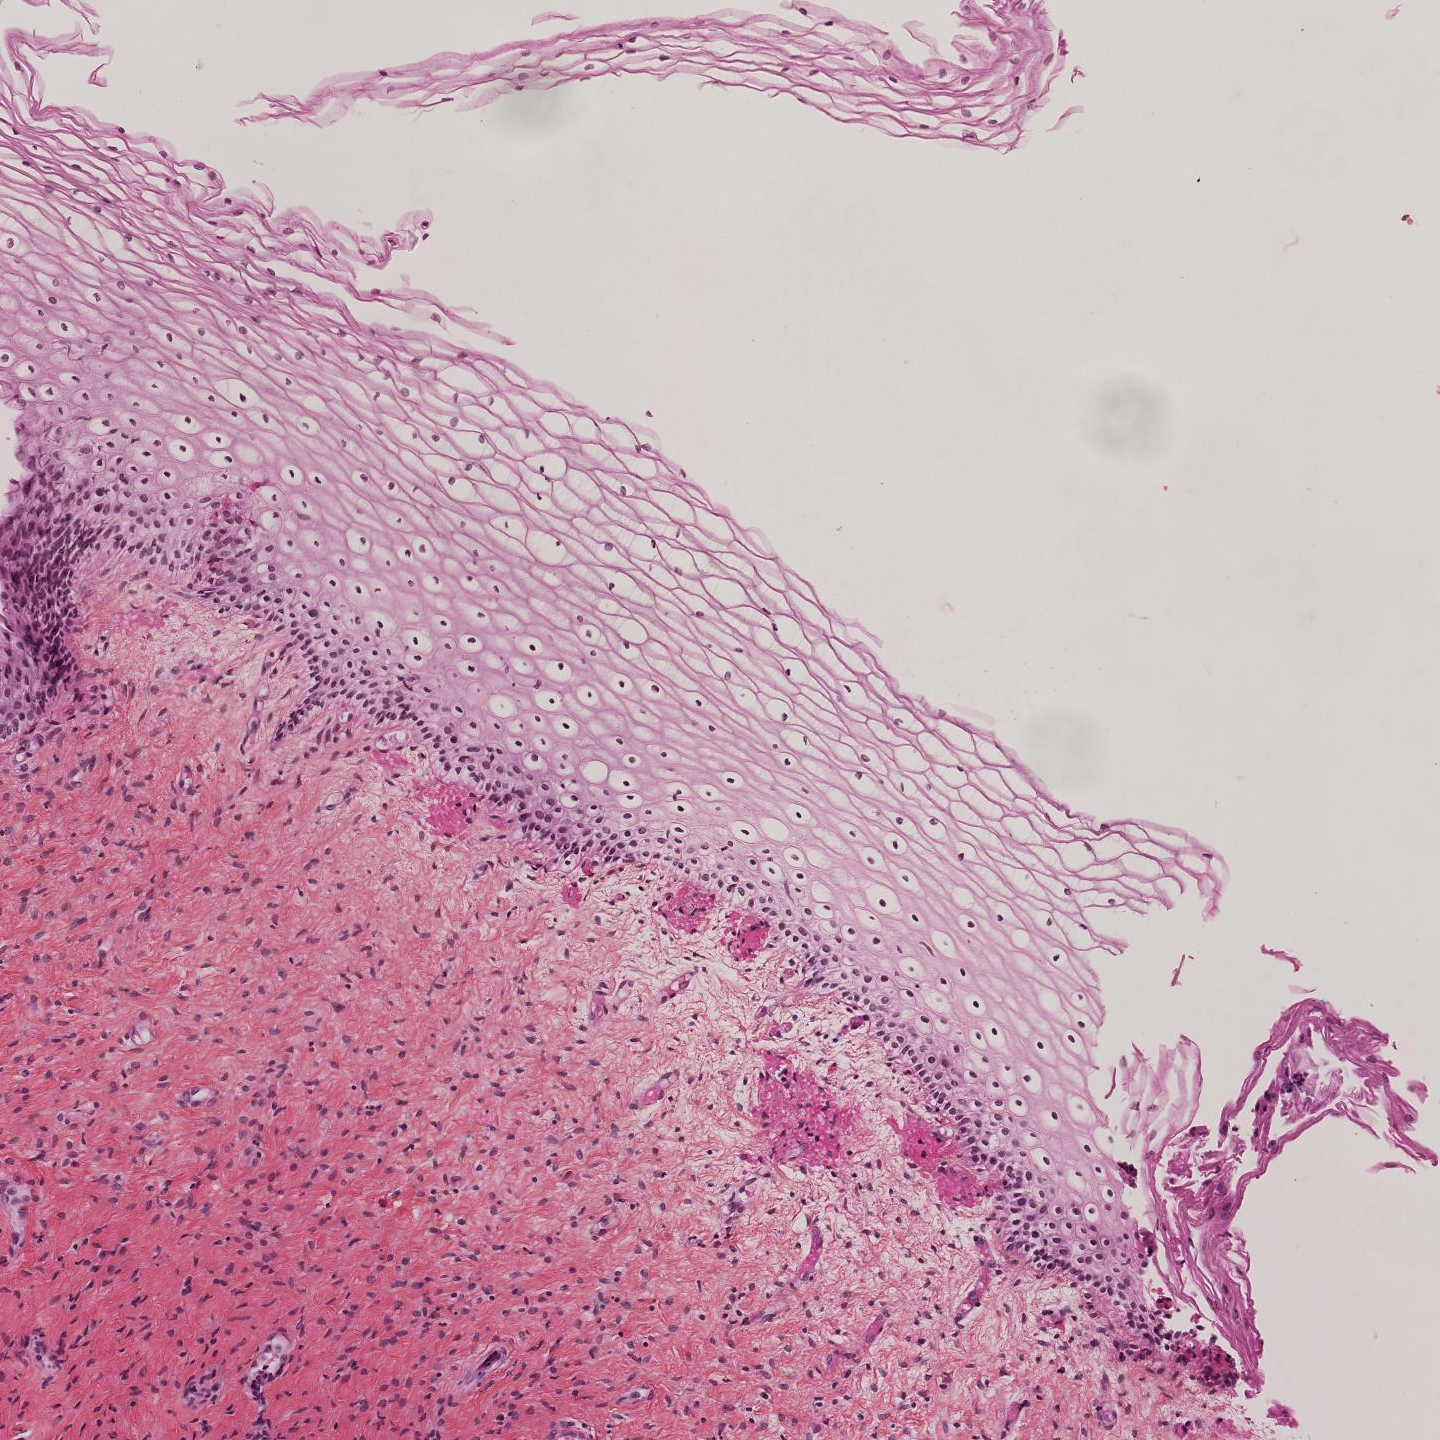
Cervical biopsy.
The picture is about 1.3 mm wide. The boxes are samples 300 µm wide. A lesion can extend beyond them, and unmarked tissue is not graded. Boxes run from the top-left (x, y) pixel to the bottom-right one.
Benign: (151, 541) to (483, 873); (646, 783) to (977, 1115)